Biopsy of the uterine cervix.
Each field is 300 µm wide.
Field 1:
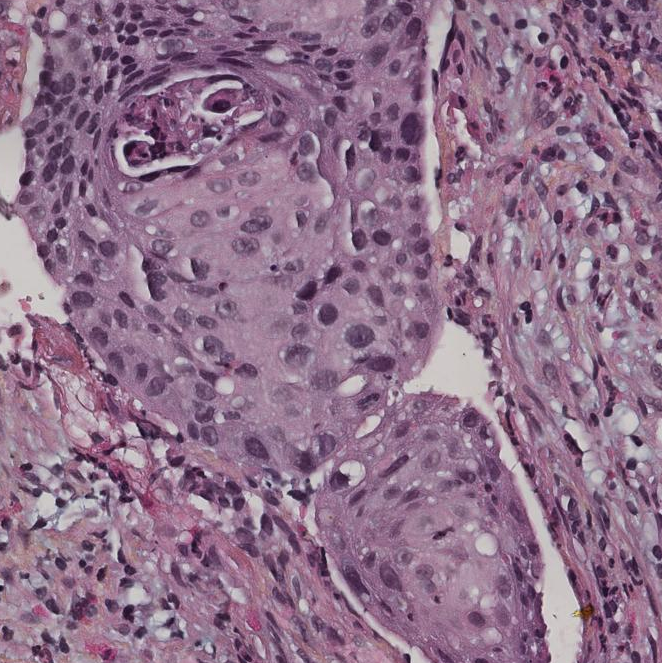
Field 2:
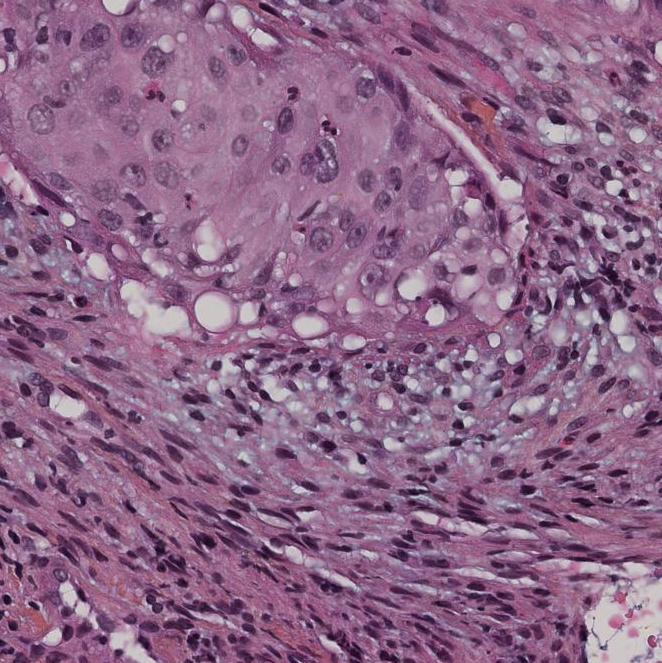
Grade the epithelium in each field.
Field 1: invasive cancer (squamous carcinoma).
Field 2: invasive cancer (squamous carcinoma).